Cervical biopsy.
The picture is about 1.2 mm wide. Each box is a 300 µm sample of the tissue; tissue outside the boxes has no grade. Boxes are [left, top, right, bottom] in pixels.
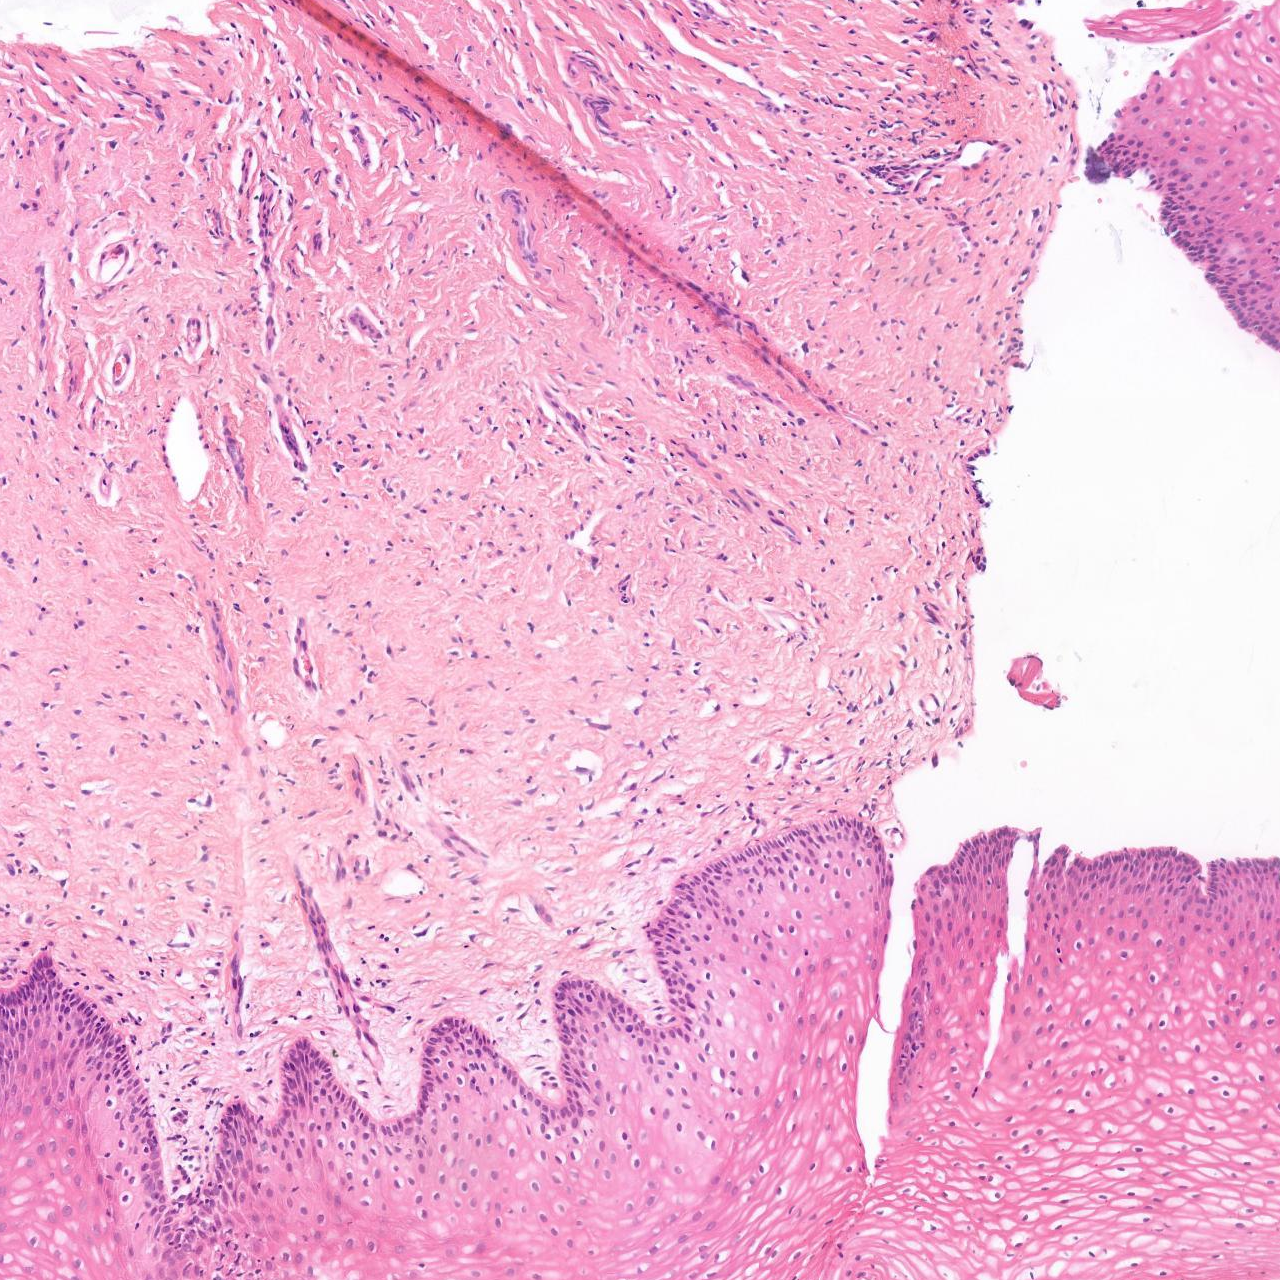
Benign: [648, 698, 958, 1007]; [172, 915, 482, 1224]